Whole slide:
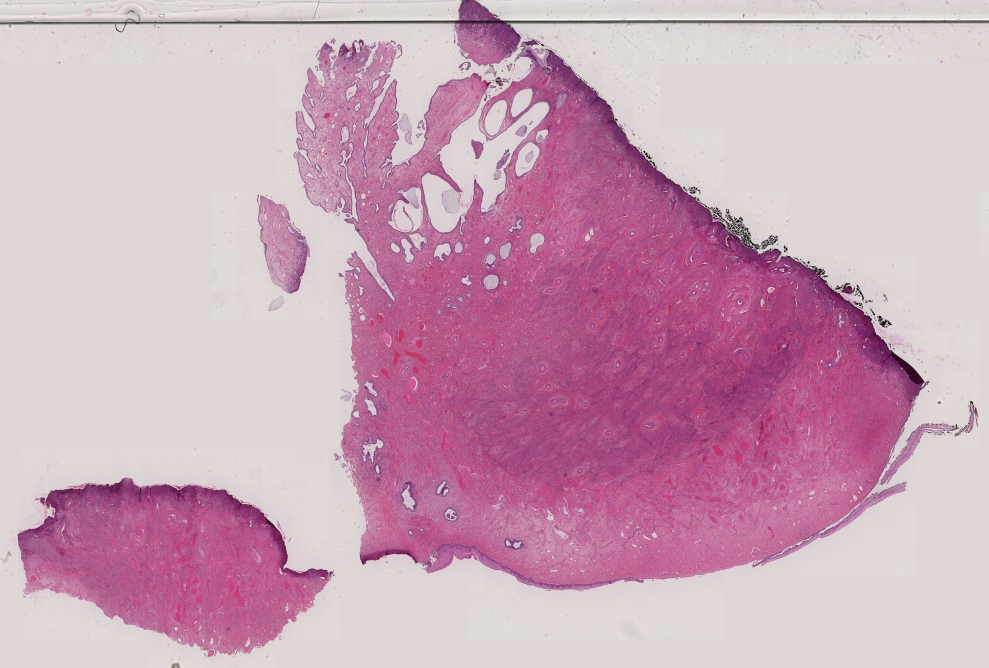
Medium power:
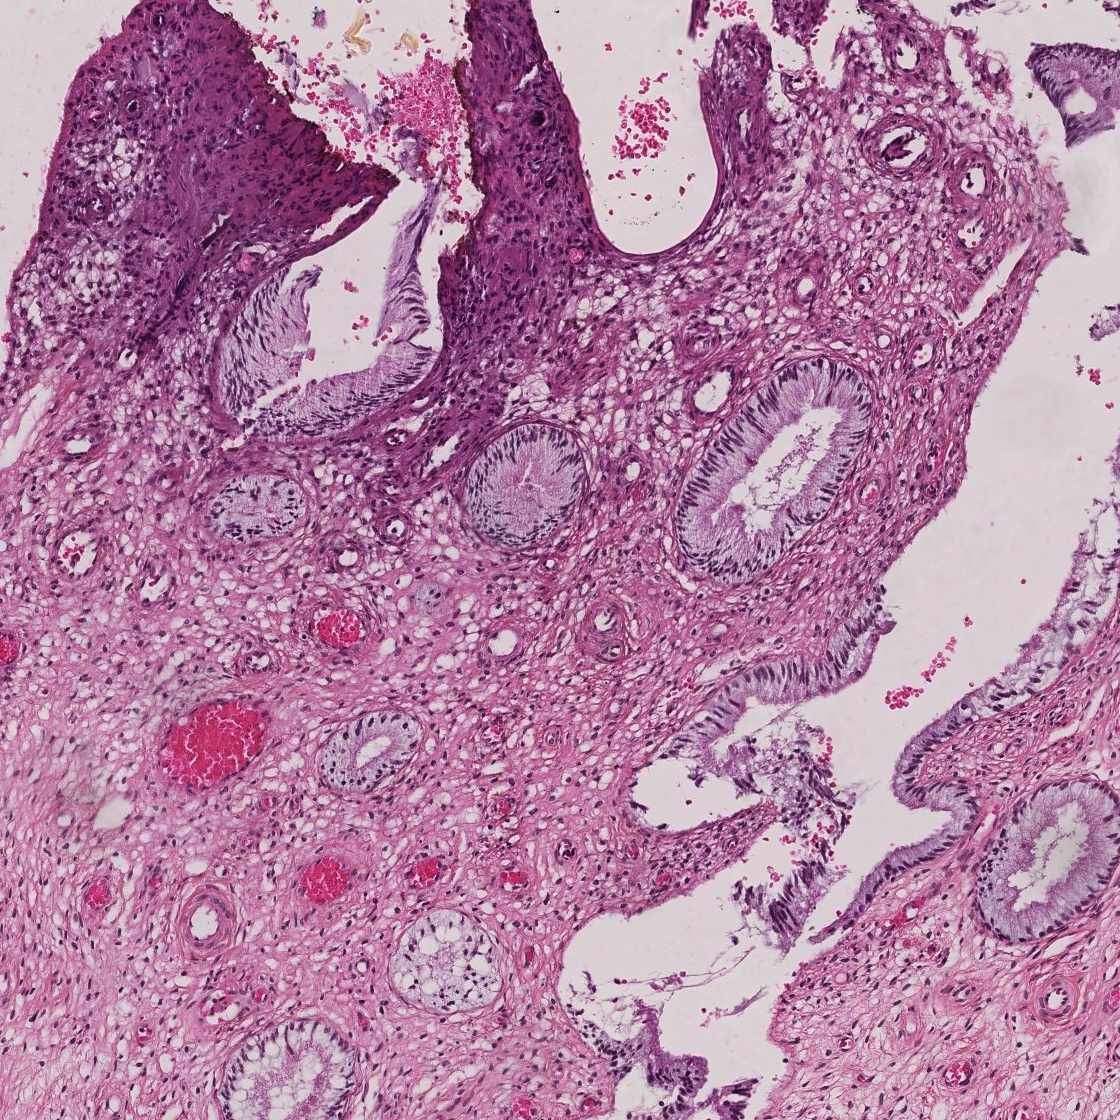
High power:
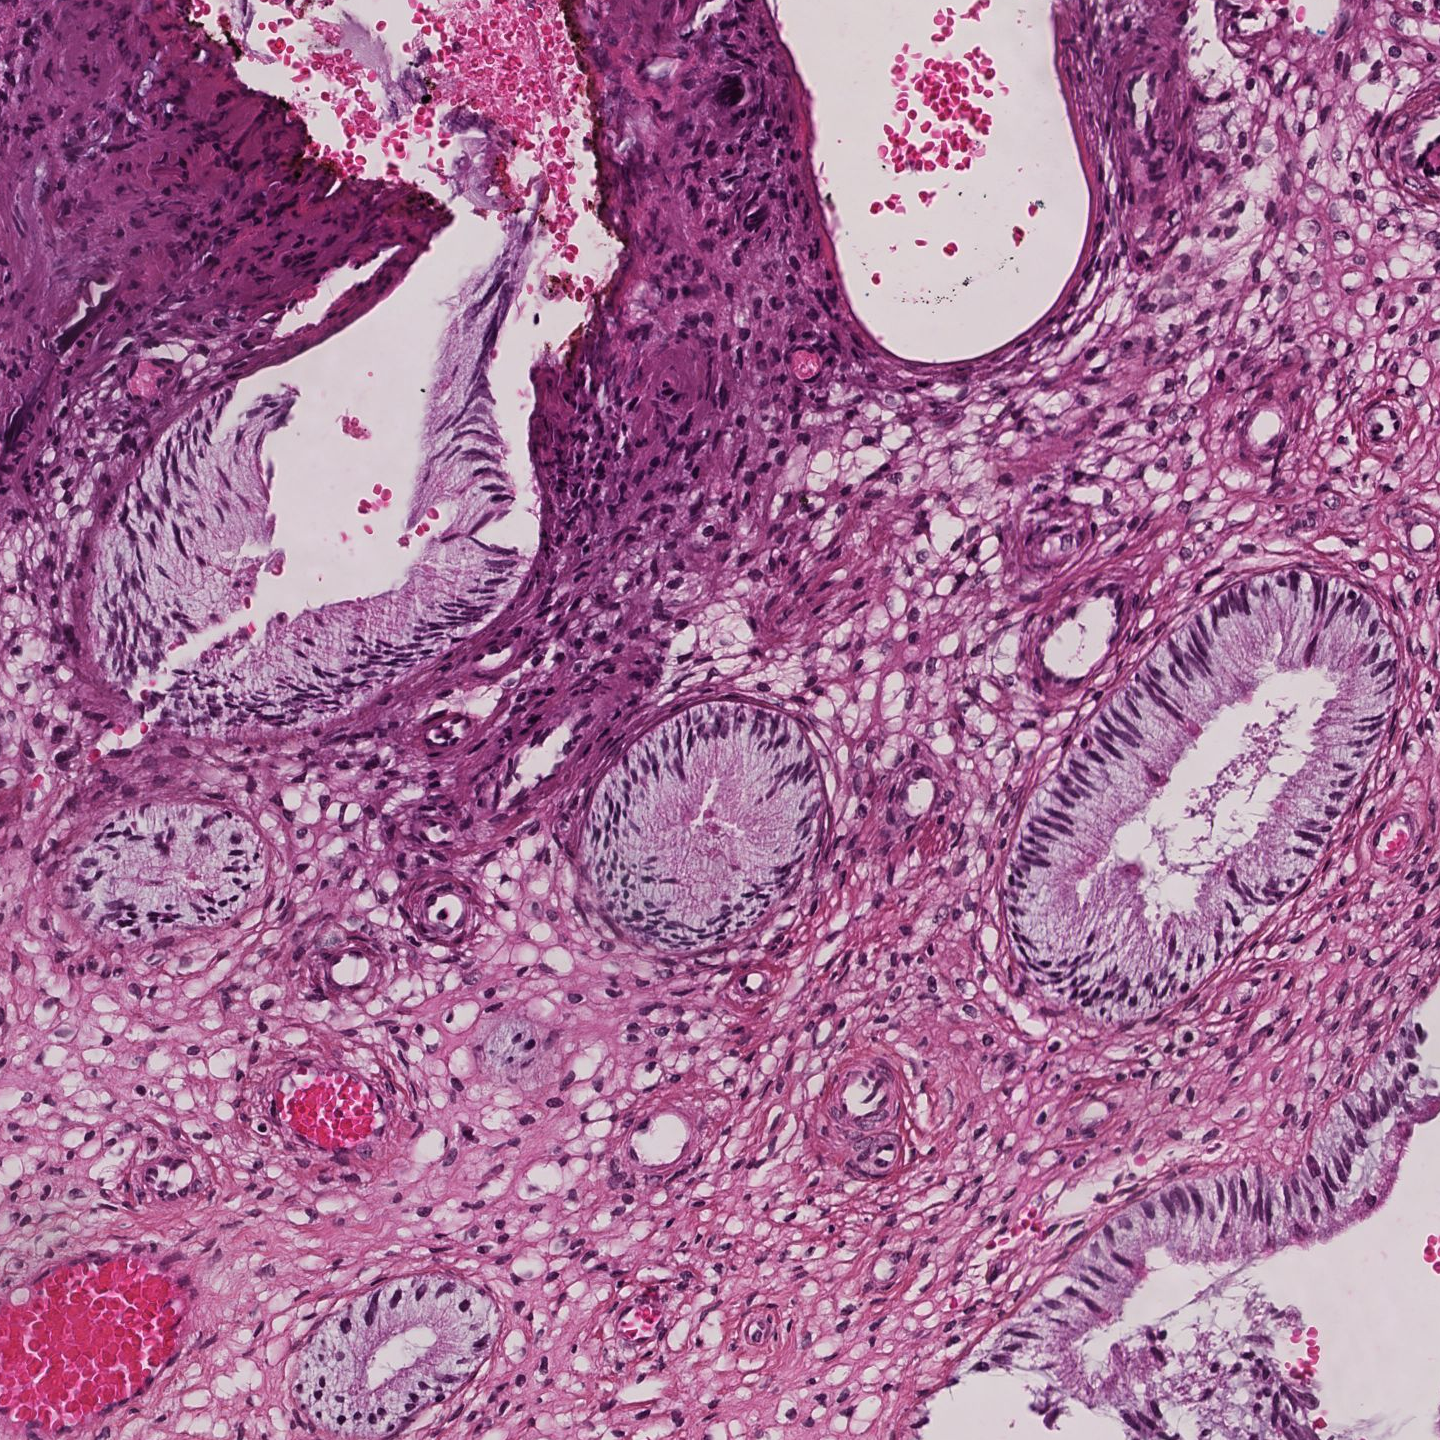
Cervical conization.
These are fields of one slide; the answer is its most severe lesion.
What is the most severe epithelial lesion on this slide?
Benign (normal or subnormal).